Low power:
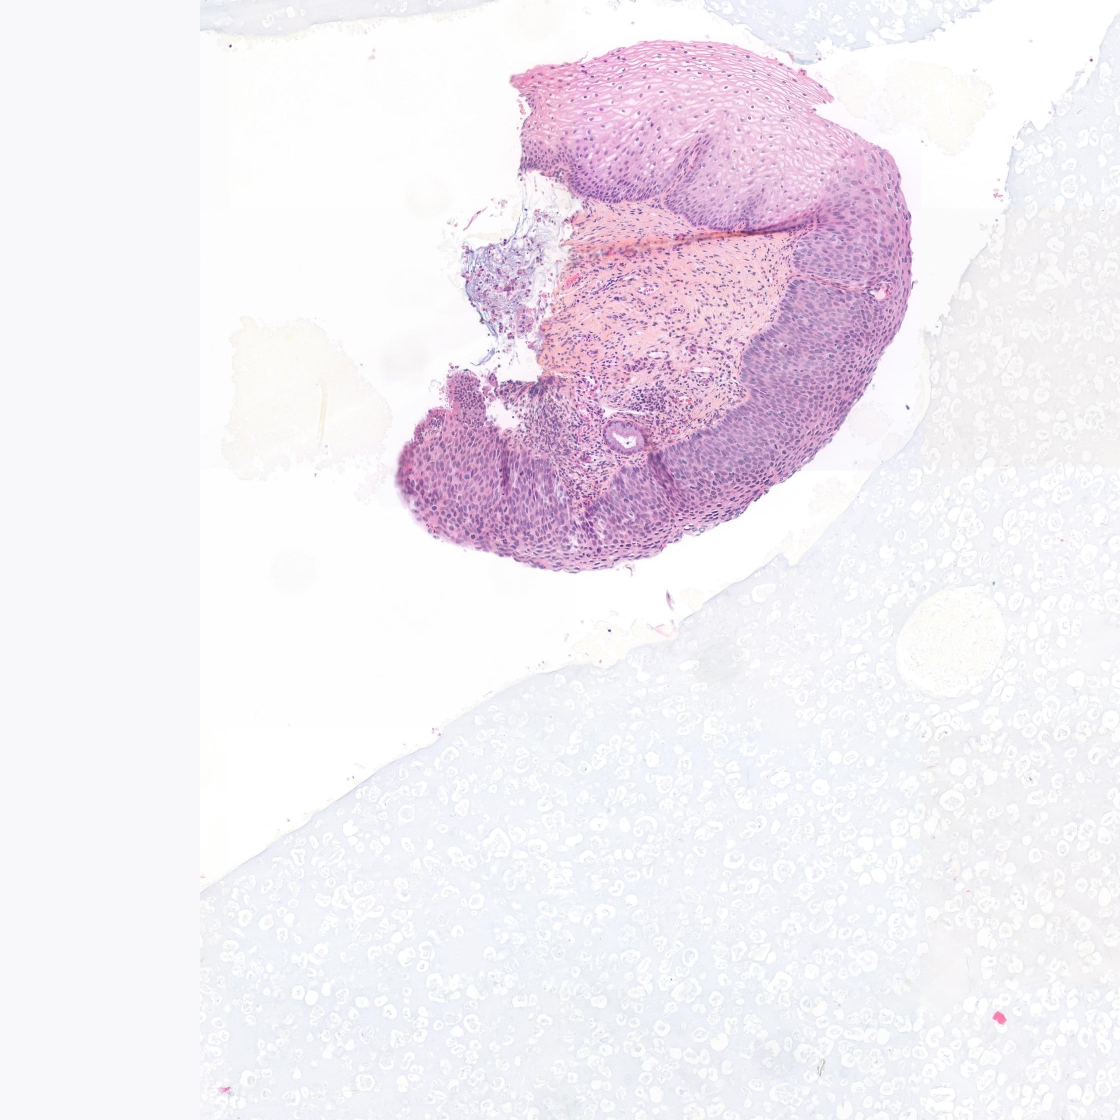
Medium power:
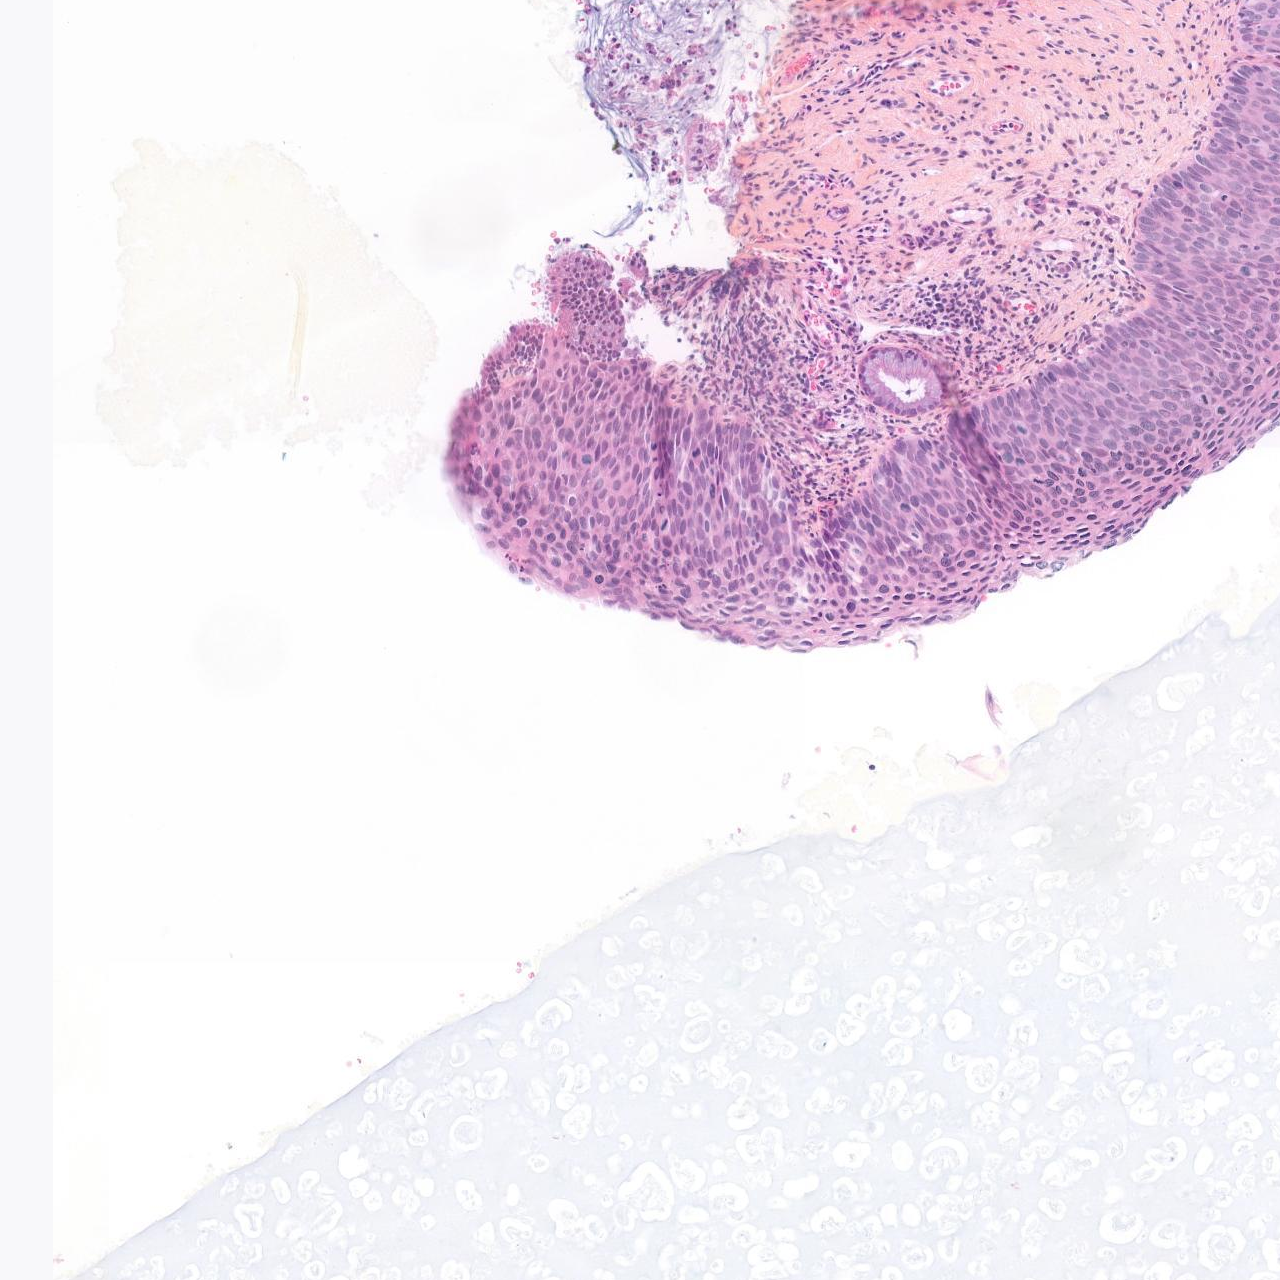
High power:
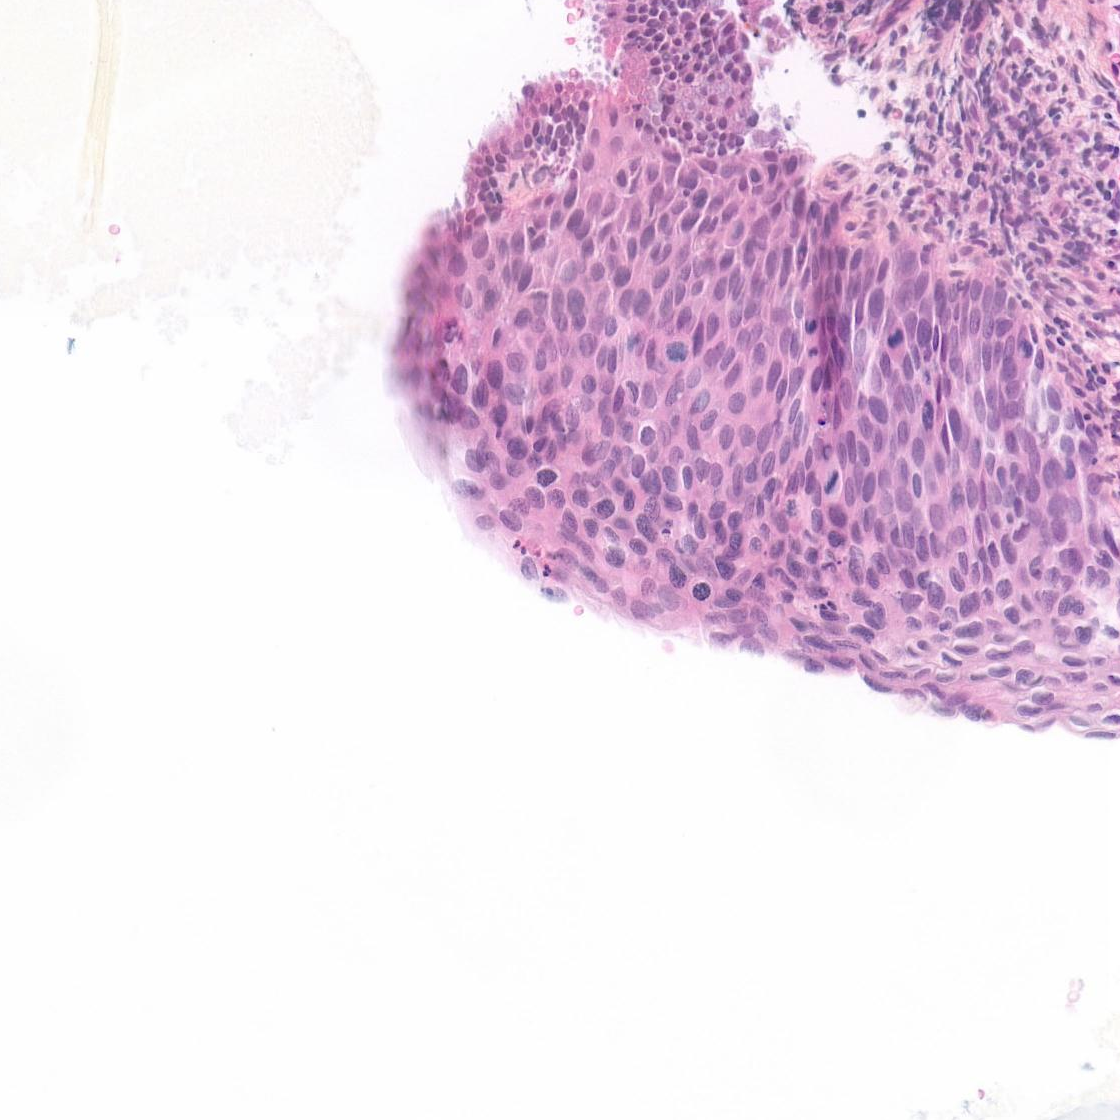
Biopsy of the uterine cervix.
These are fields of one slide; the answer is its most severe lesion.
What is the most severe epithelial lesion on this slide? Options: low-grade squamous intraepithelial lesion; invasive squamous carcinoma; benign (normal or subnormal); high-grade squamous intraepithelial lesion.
High-grade squamous intraepithelial lesion.